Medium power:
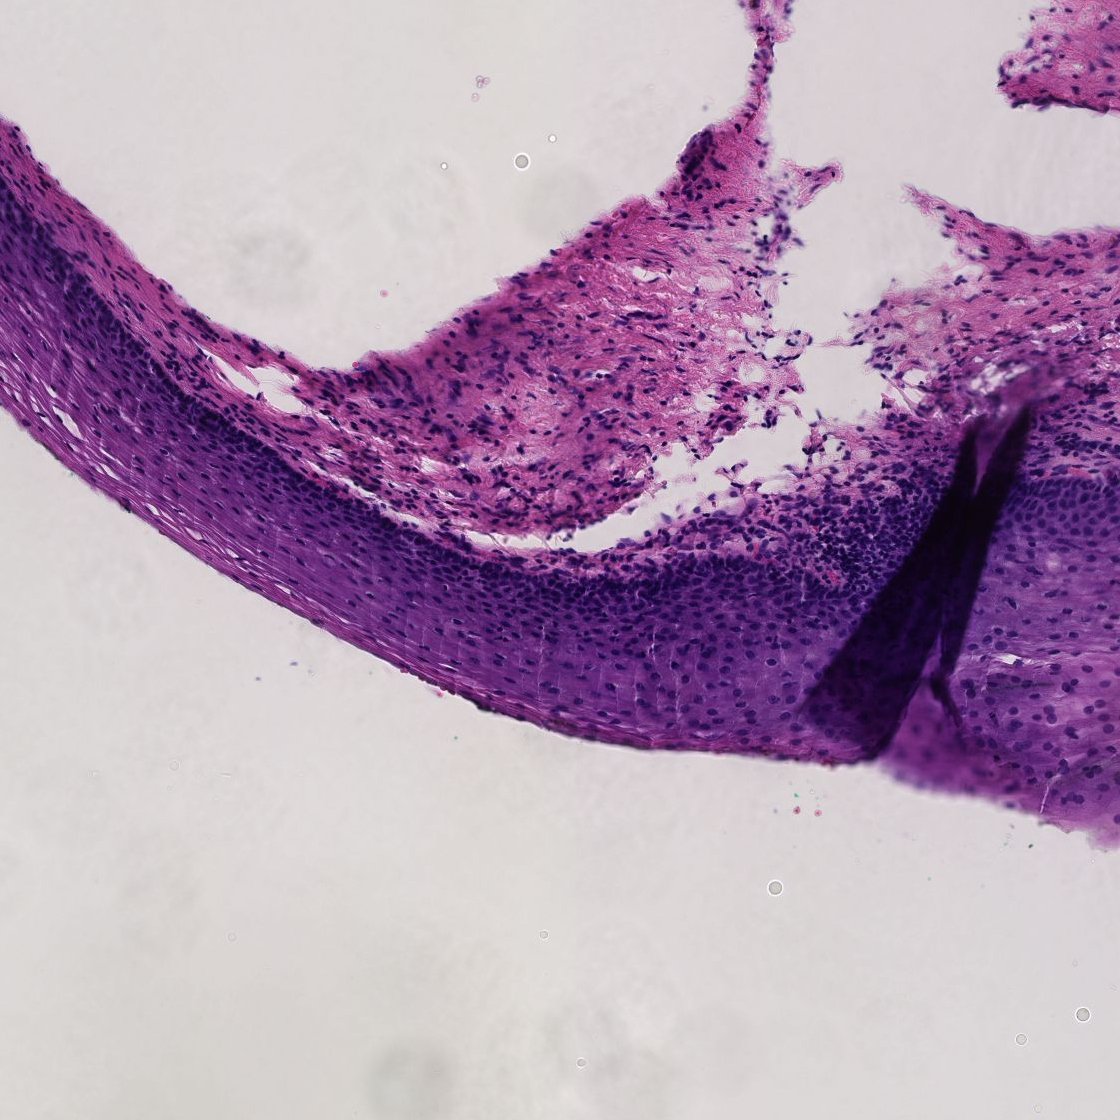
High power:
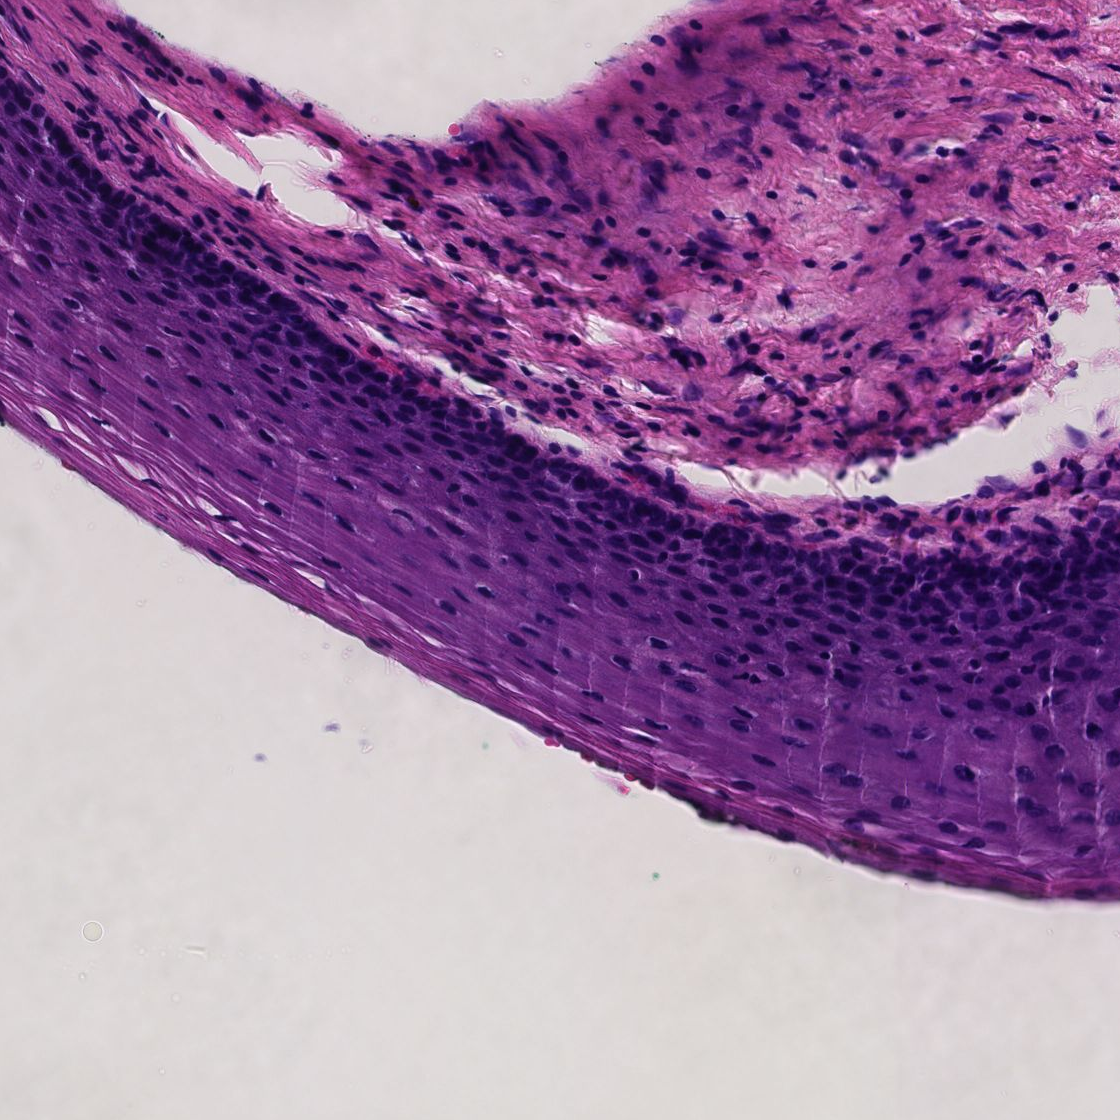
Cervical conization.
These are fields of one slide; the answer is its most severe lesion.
Most severe finding on the slide: benign (normal or subnormal).